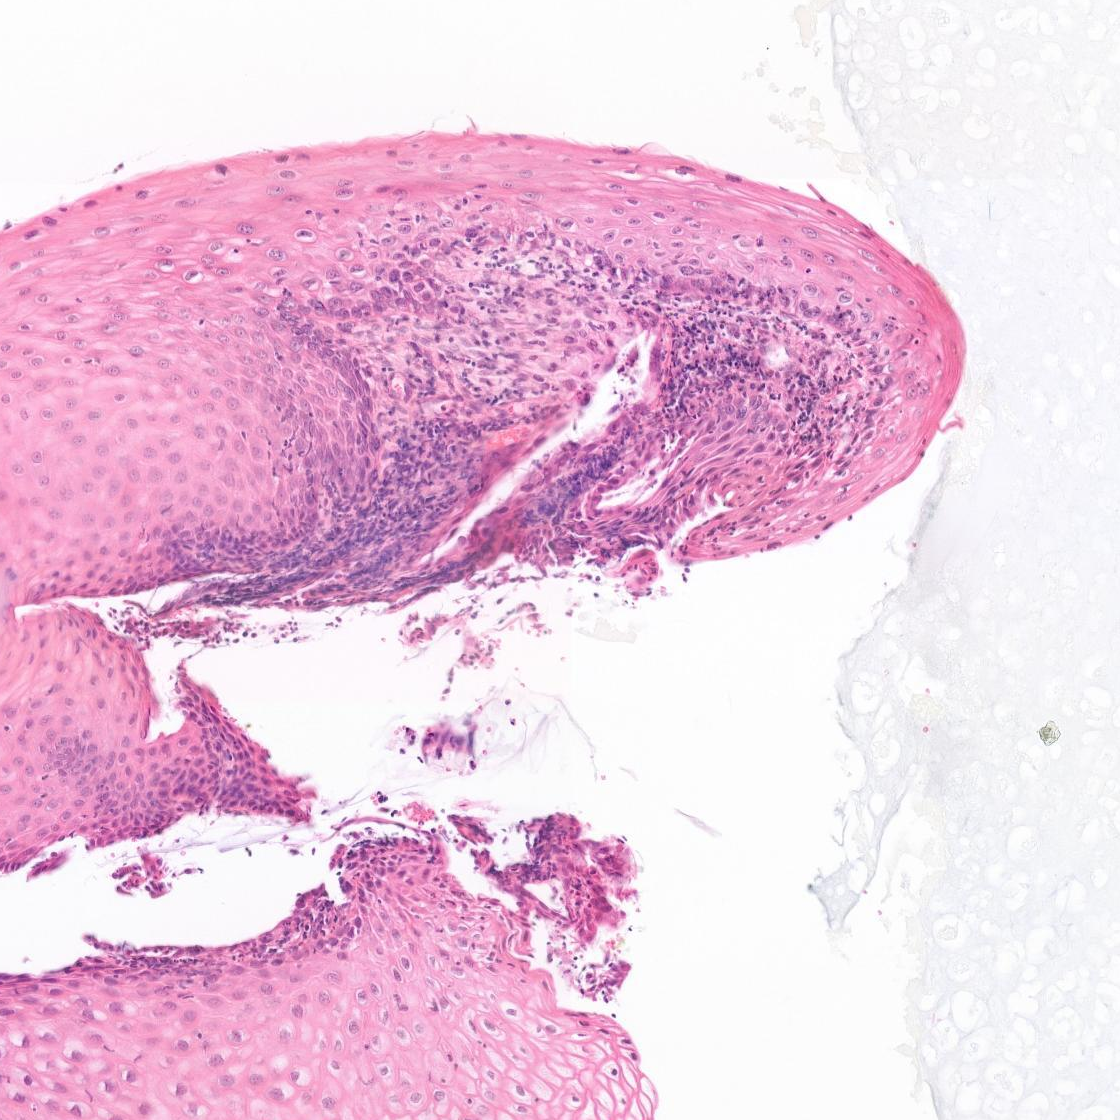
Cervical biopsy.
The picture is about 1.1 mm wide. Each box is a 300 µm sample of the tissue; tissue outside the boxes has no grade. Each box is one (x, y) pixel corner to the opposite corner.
Benign: (326, 87) to (636, 396); (750, 241) to (1060, 550); (4, 357) to (314, 666)